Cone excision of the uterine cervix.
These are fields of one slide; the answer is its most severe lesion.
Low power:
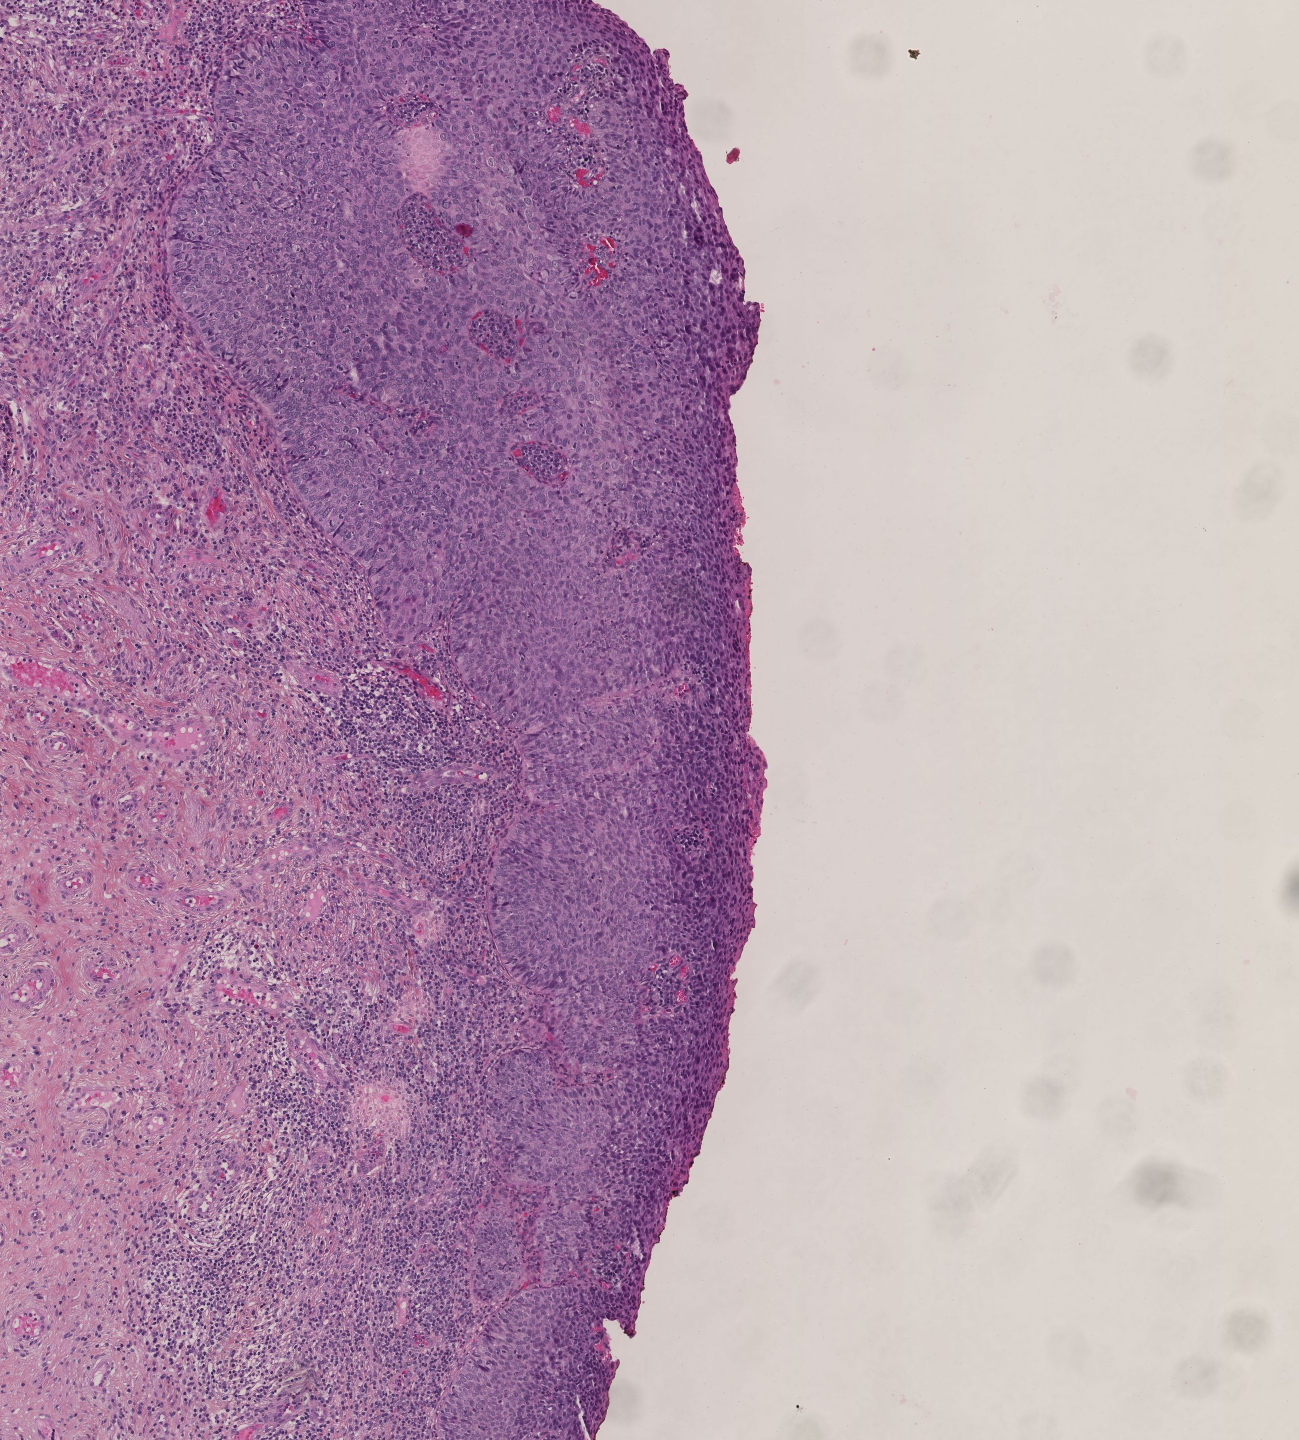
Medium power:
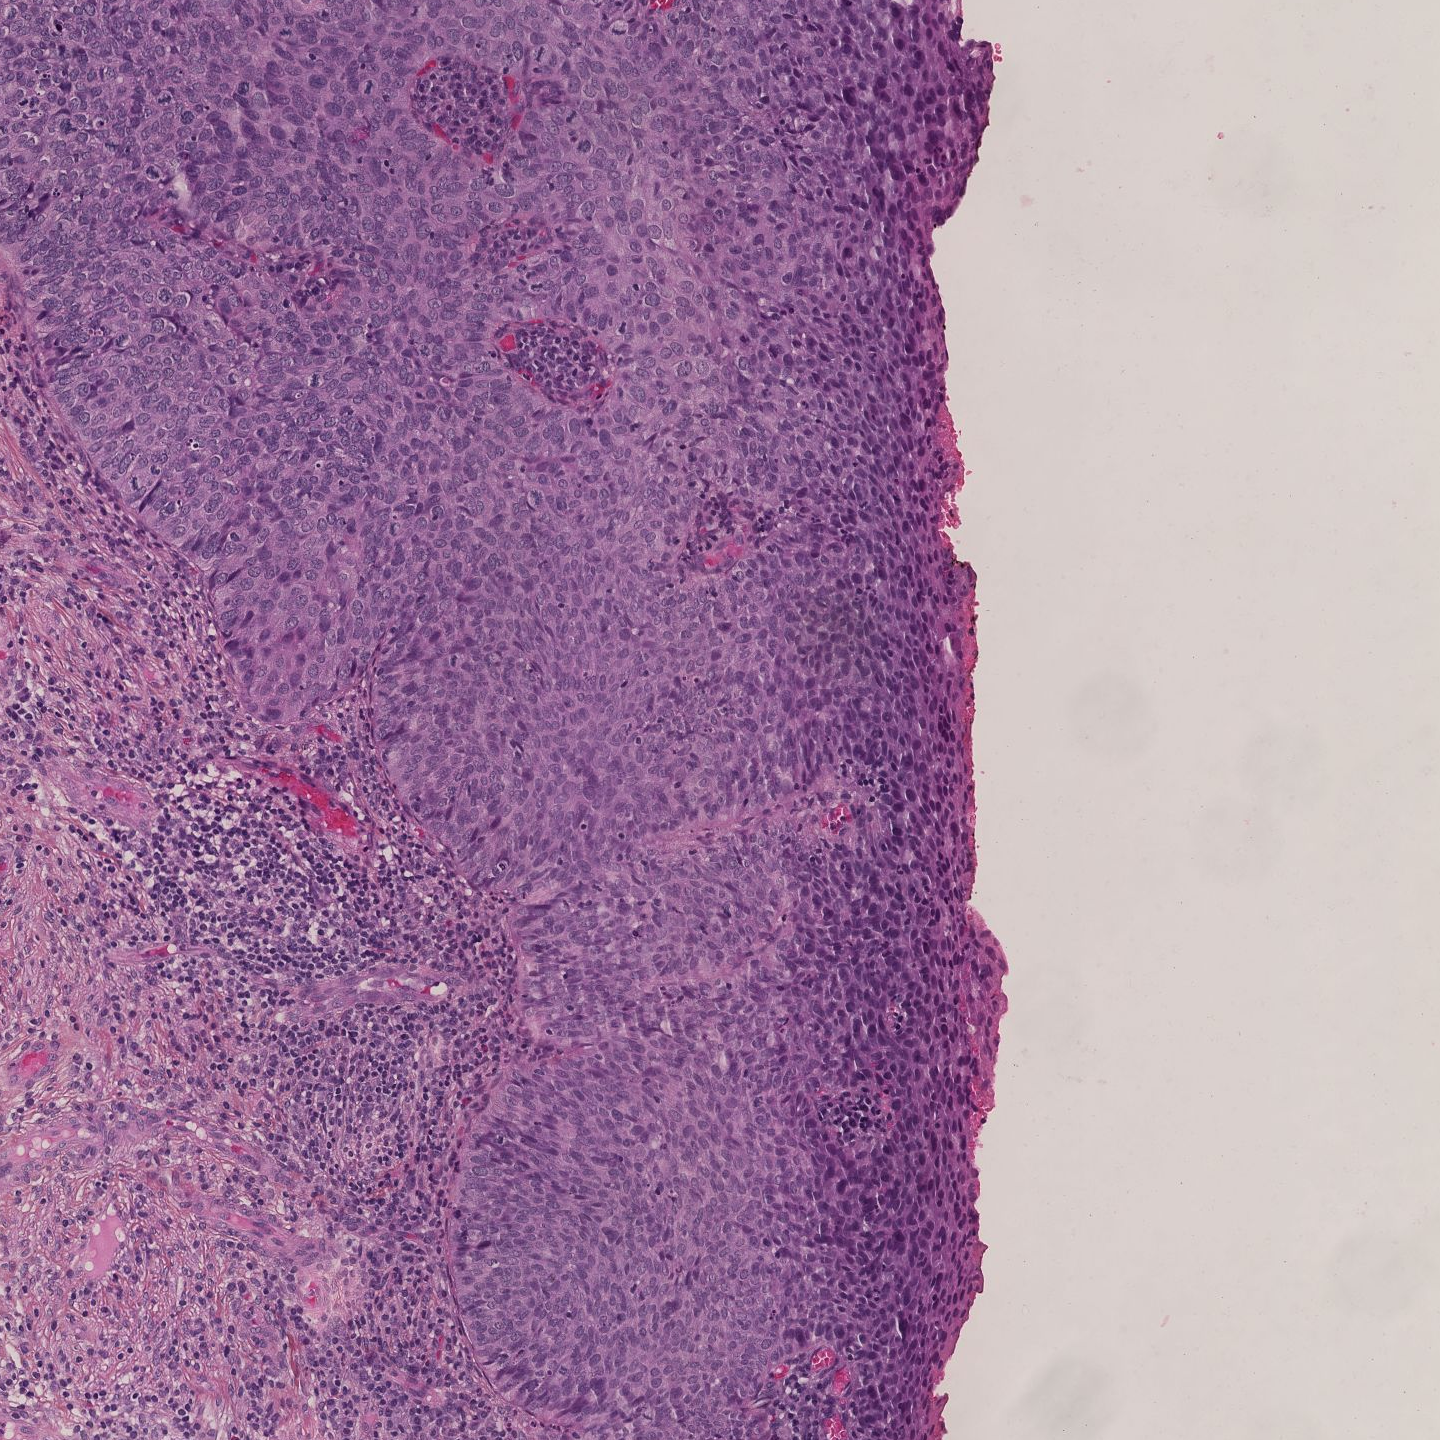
Most severe finding on the slide: HSIL (high-grade squamous intraepithelial lesion).